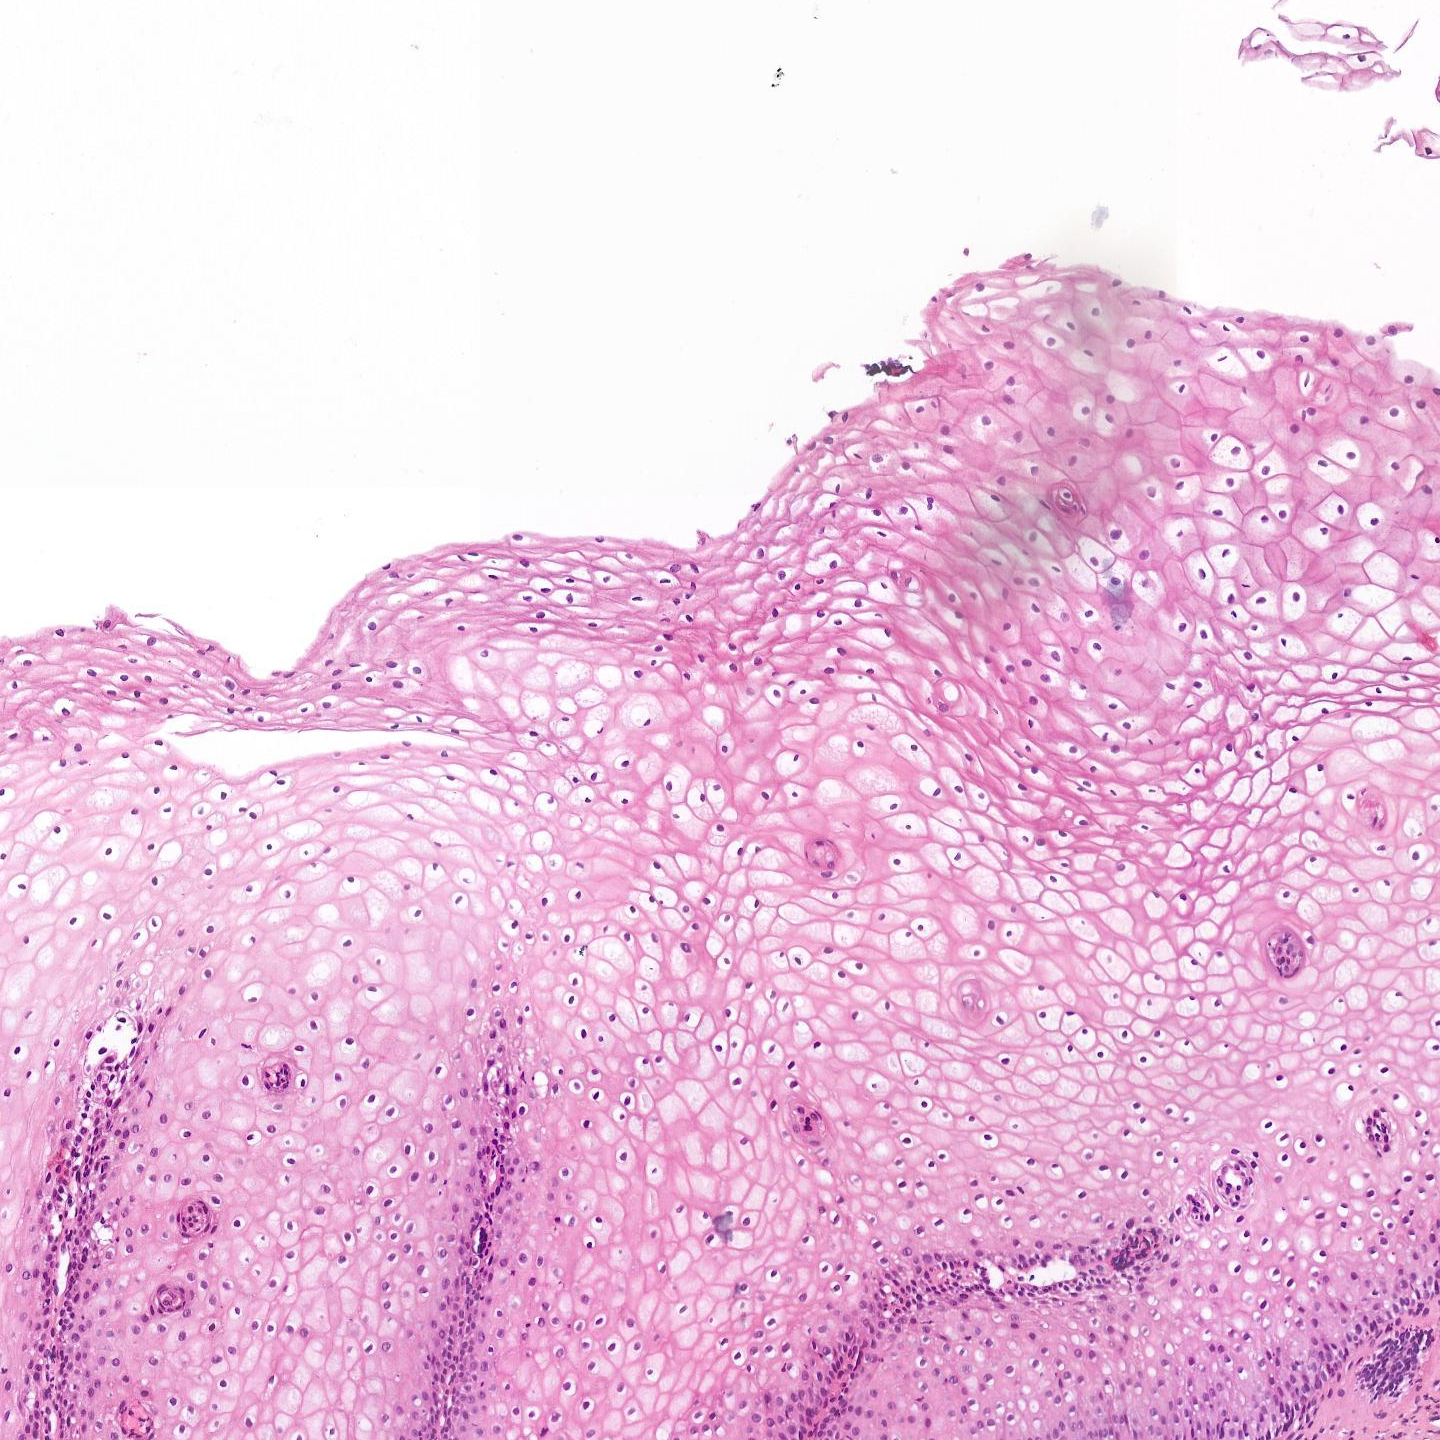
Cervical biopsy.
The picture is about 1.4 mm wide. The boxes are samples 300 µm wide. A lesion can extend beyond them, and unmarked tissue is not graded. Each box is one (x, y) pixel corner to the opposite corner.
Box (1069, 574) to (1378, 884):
Benign (normal or subnormal).
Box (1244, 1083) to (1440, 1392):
Benign (normal or subnormal).
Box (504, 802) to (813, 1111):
Benign (normal or subnormal).